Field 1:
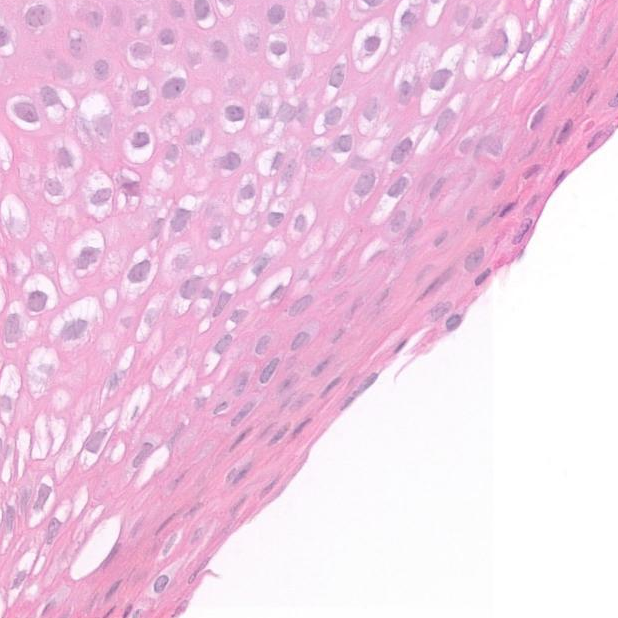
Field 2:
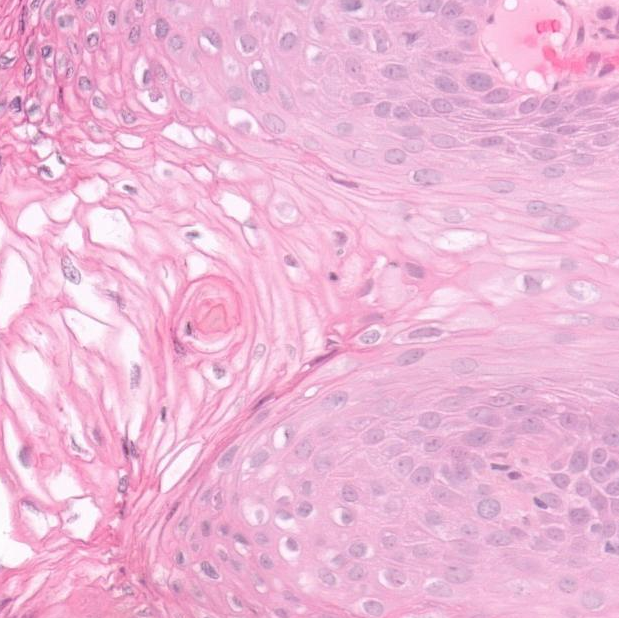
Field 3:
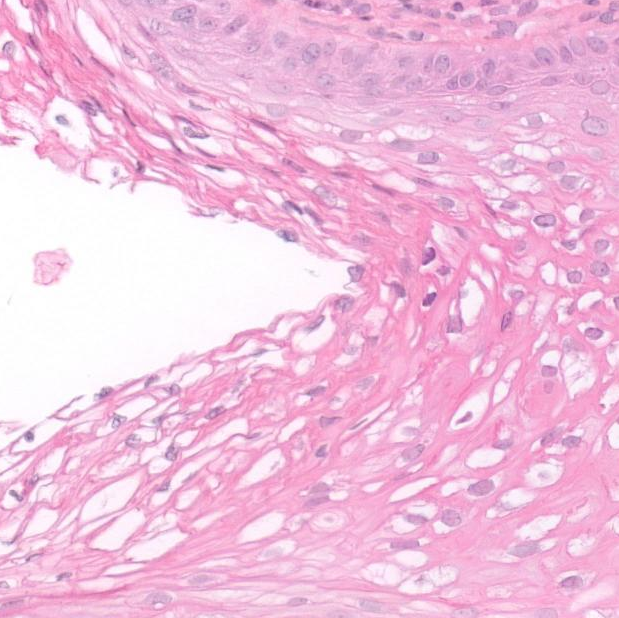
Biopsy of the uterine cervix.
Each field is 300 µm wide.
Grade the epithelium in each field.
Field 1: LSIL (low-grade squamous intraepithelial lesion).
Field 2: LSIL (low-grade squamous intraepithelial lesion).
Field 3: LSIL (low-grade squamous intraepithelial lesion).